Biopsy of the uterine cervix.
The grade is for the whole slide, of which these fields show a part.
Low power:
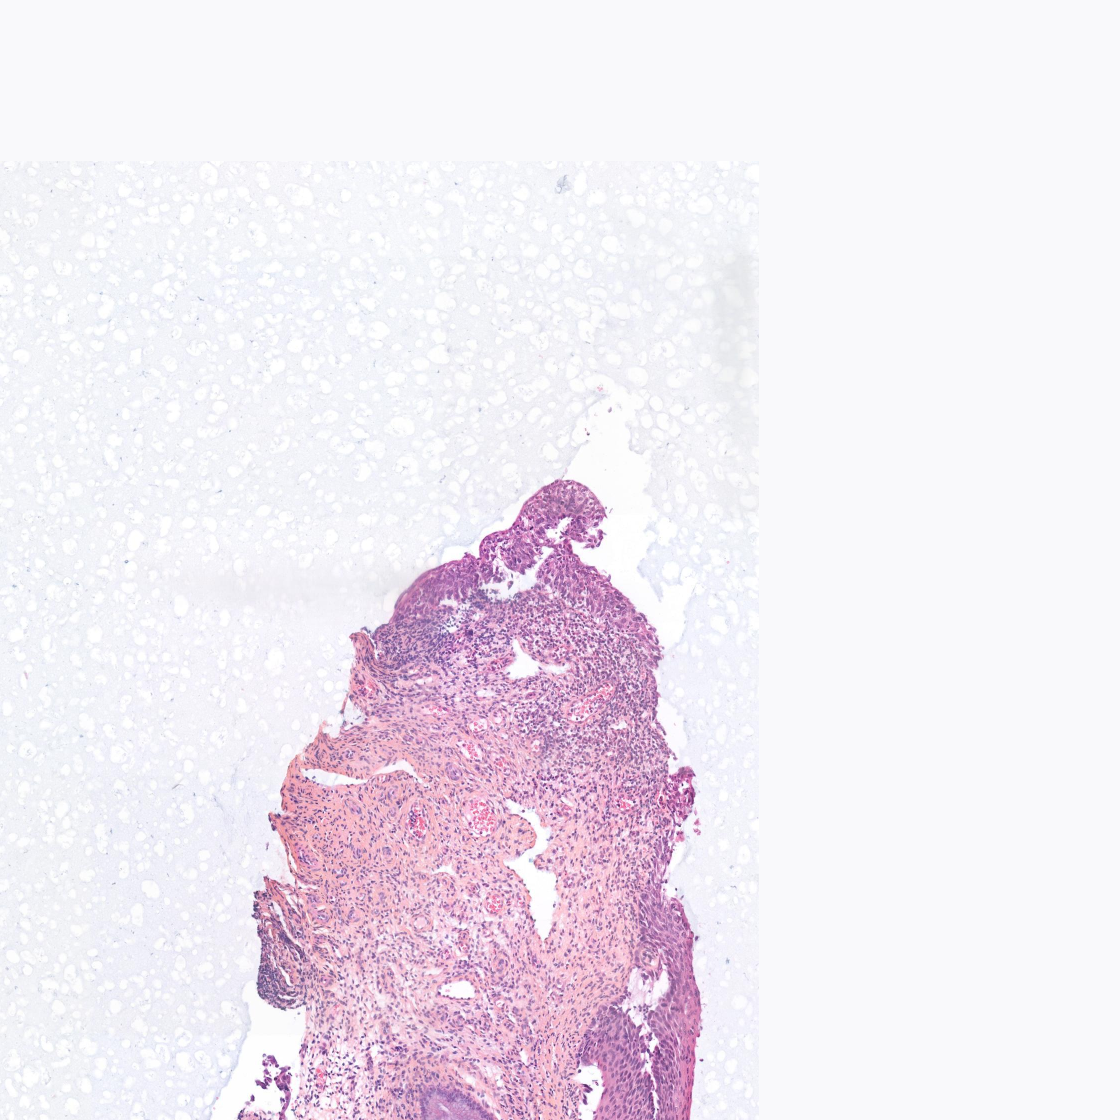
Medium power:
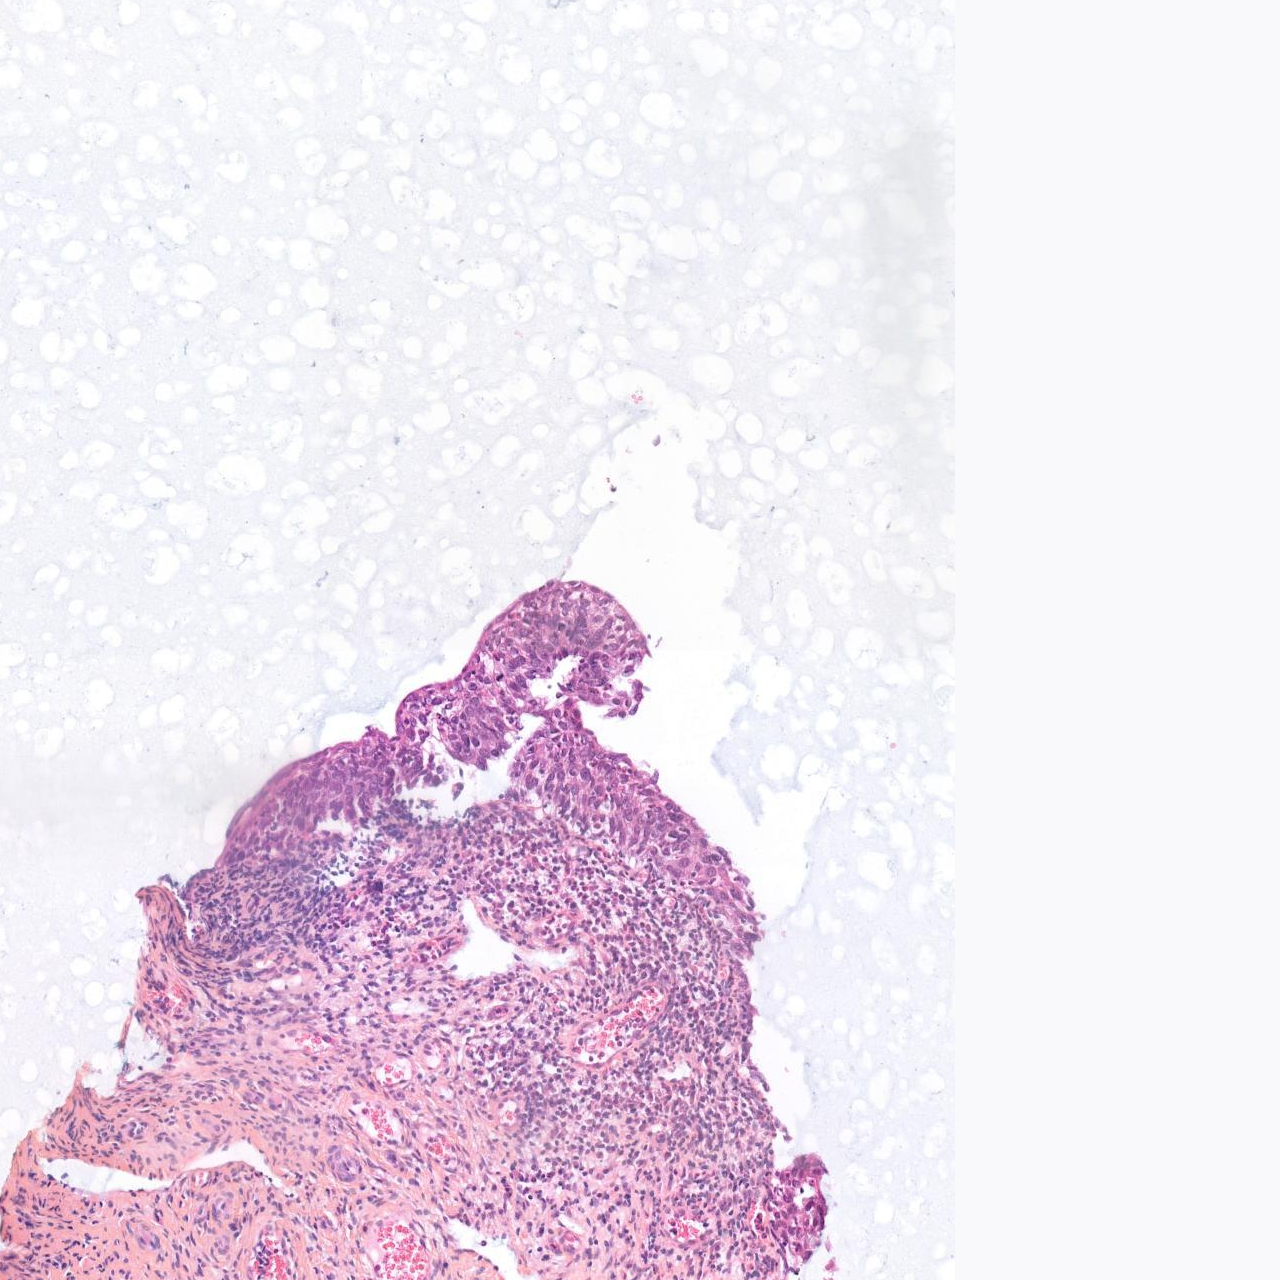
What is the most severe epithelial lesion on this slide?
HSIL (high-grade squamous intraepithelial lesion).